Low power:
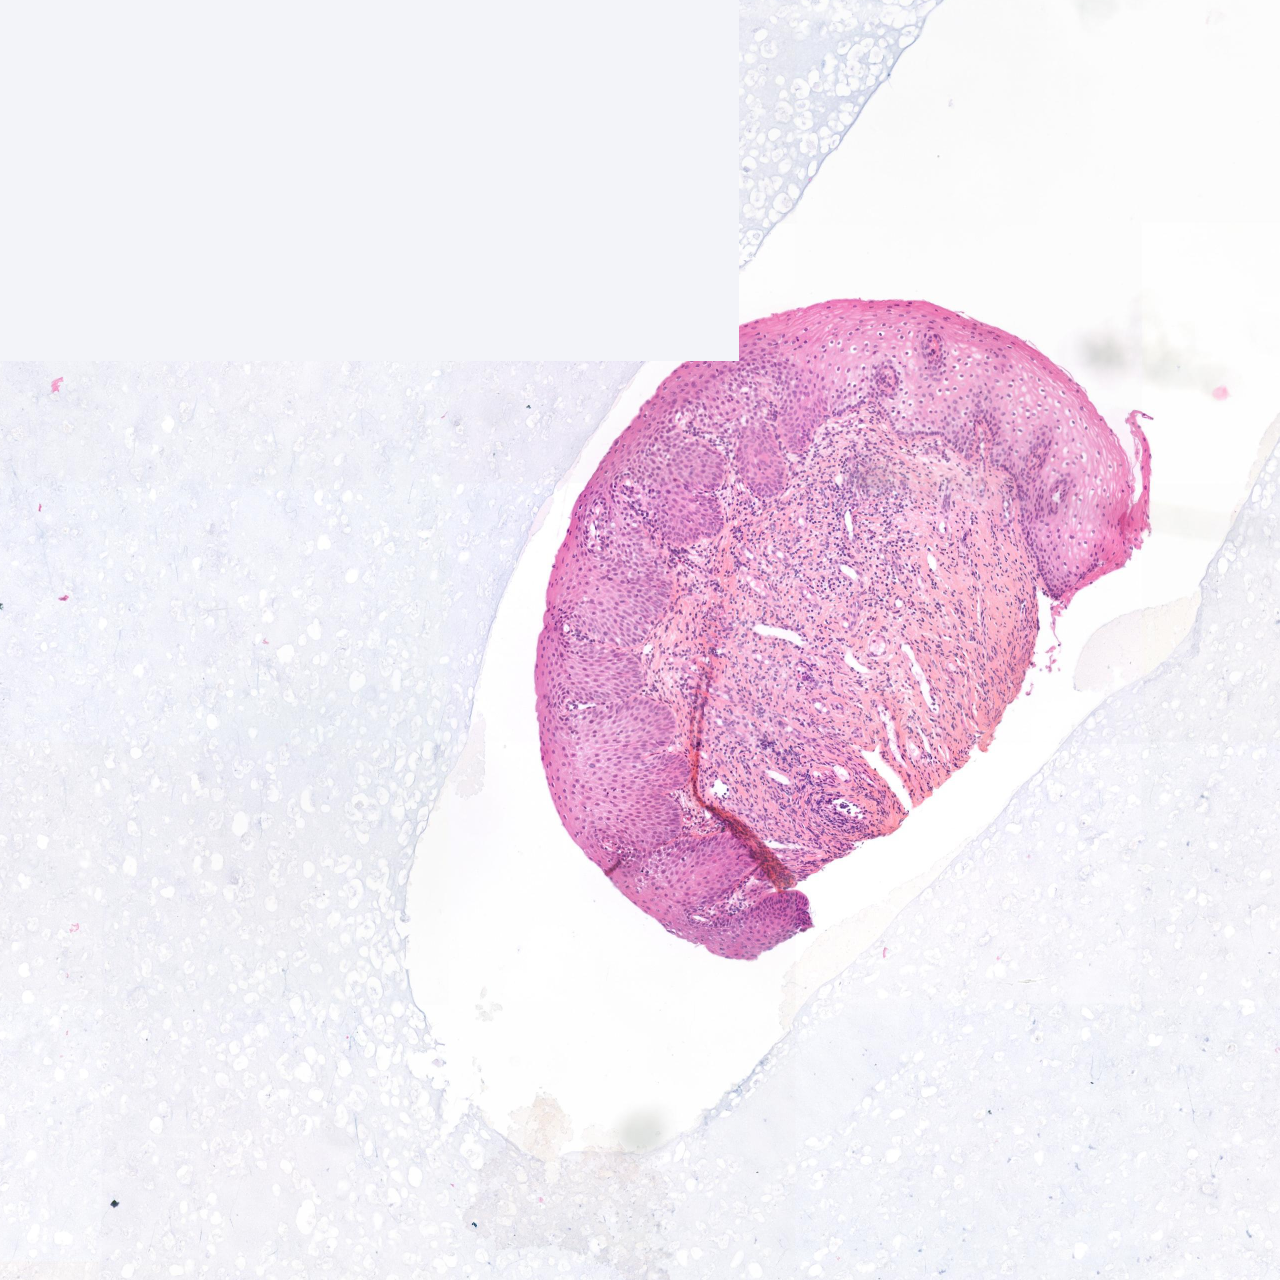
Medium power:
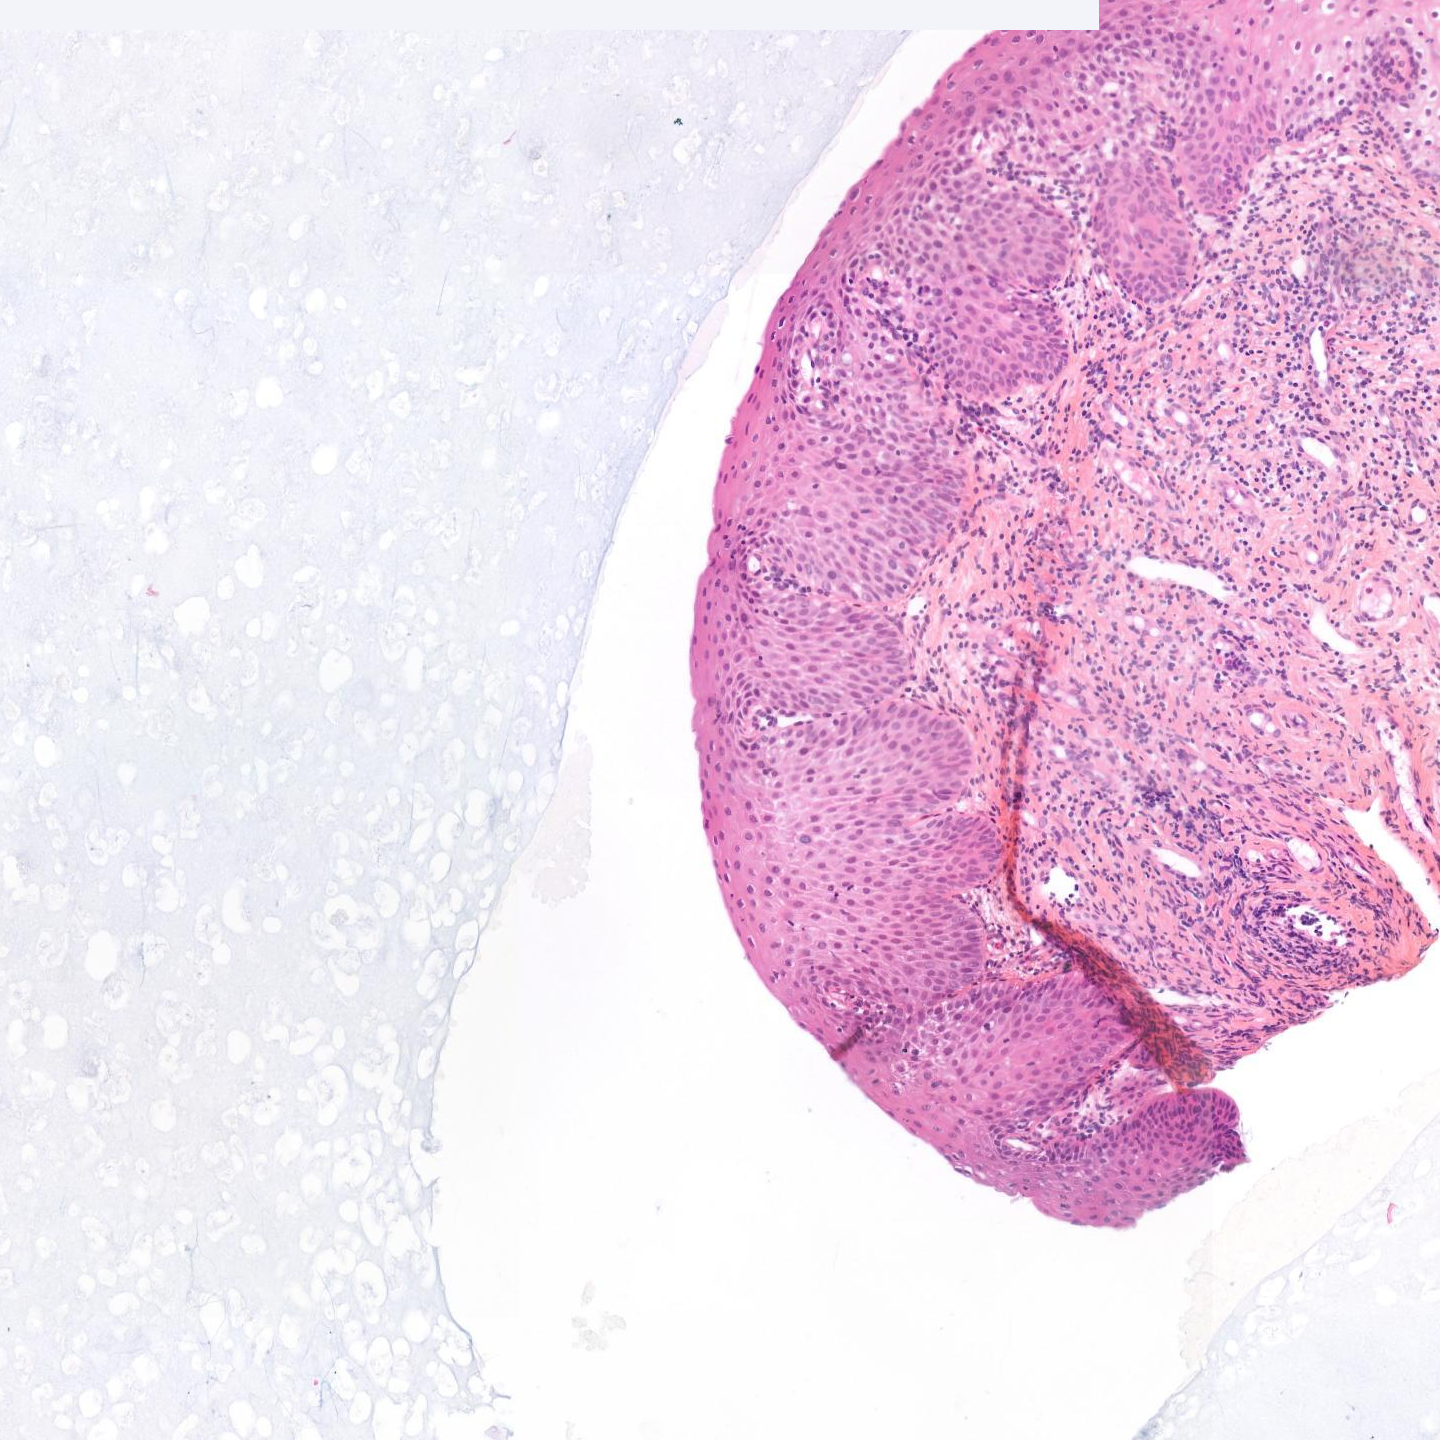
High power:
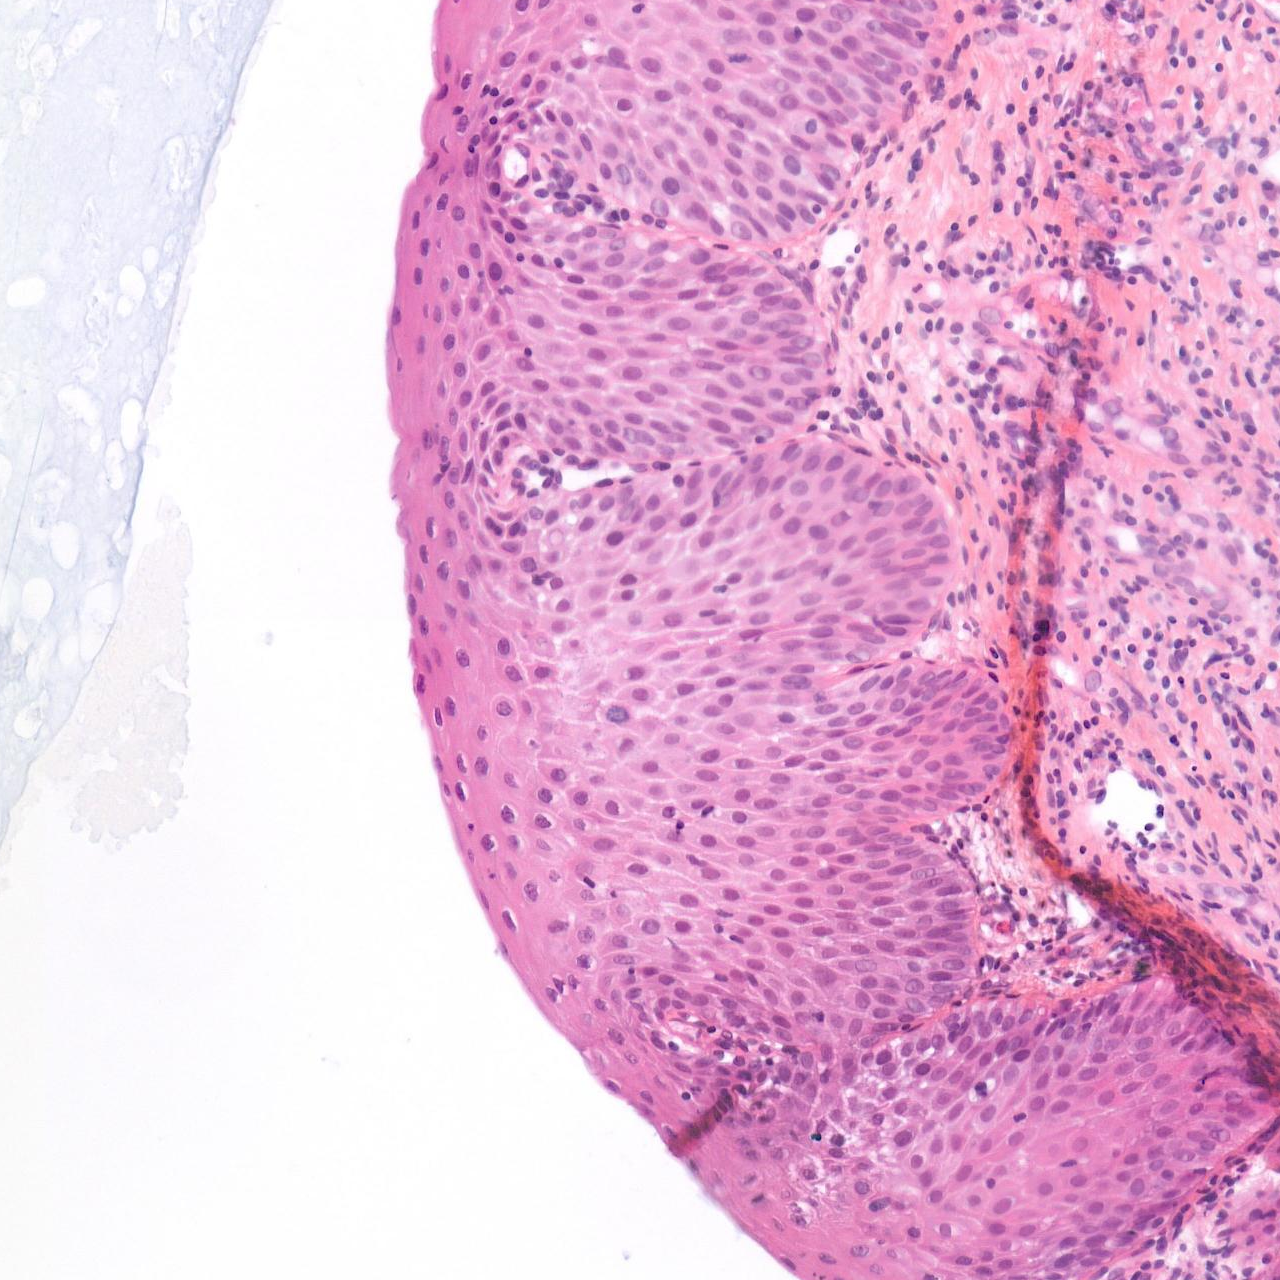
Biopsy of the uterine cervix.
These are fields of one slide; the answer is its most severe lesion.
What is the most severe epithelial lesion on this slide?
Slide grade: benign (normal or subnormal).